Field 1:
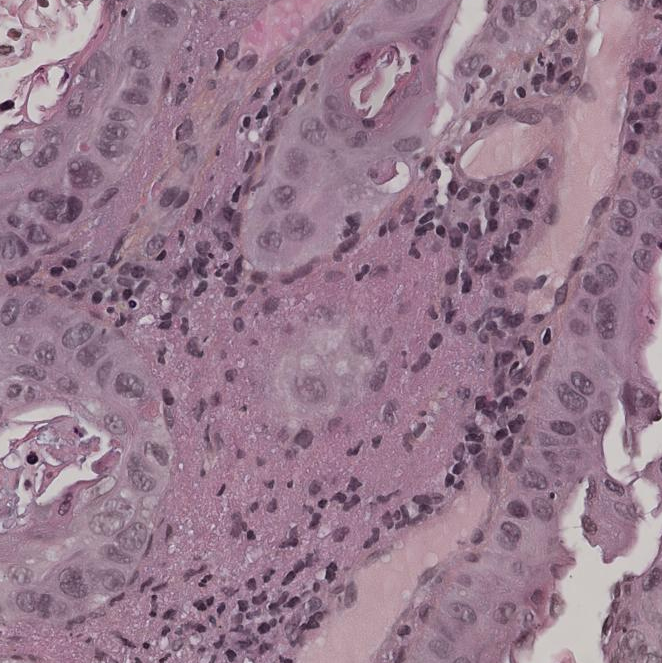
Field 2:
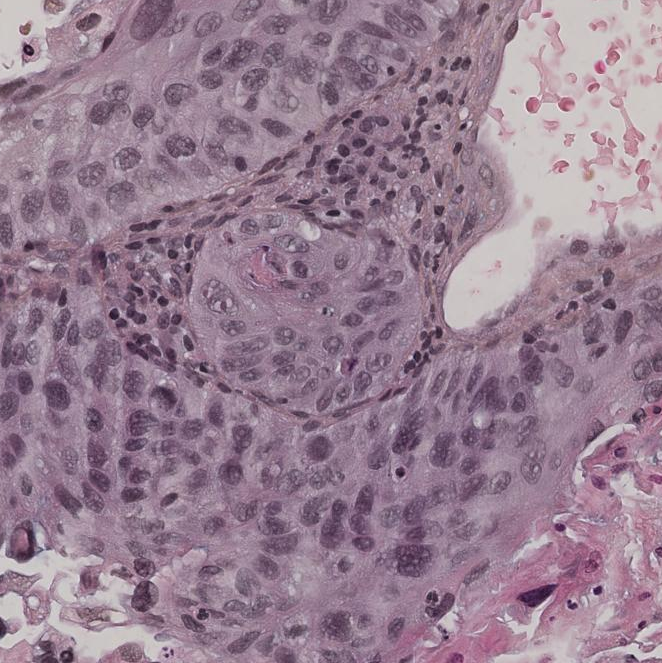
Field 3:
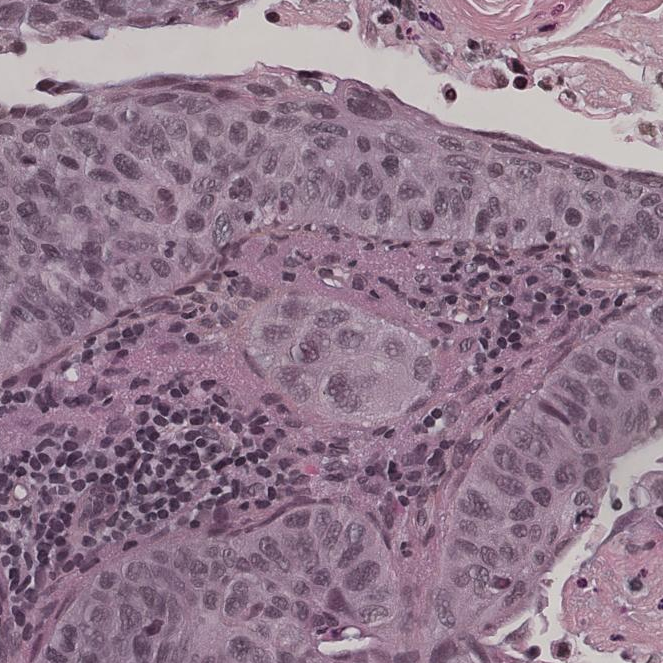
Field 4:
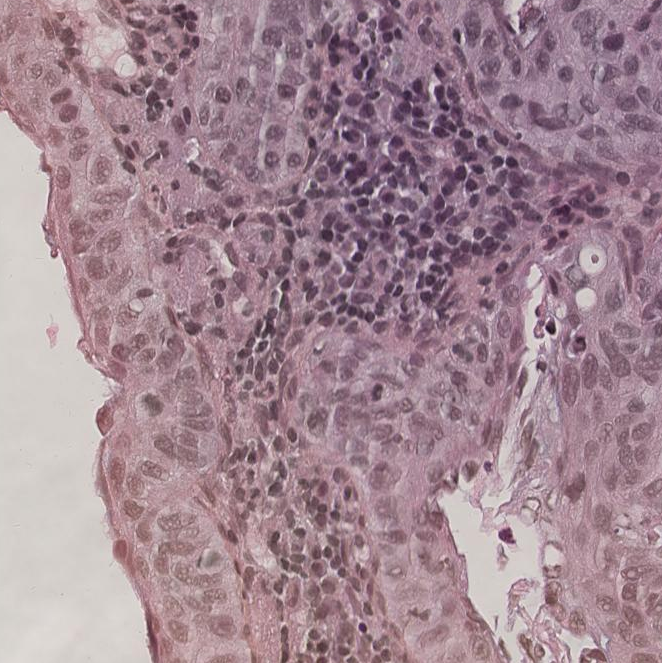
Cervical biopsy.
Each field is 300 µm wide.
Field 1: invasive cancer (squamous carcinoma).
Field 2: invasive cancer (squamous carcinoma).
Field 3: invasive cancer (squamous carcinoma).
Field 4: invasive cancer (squamous carcinoma).